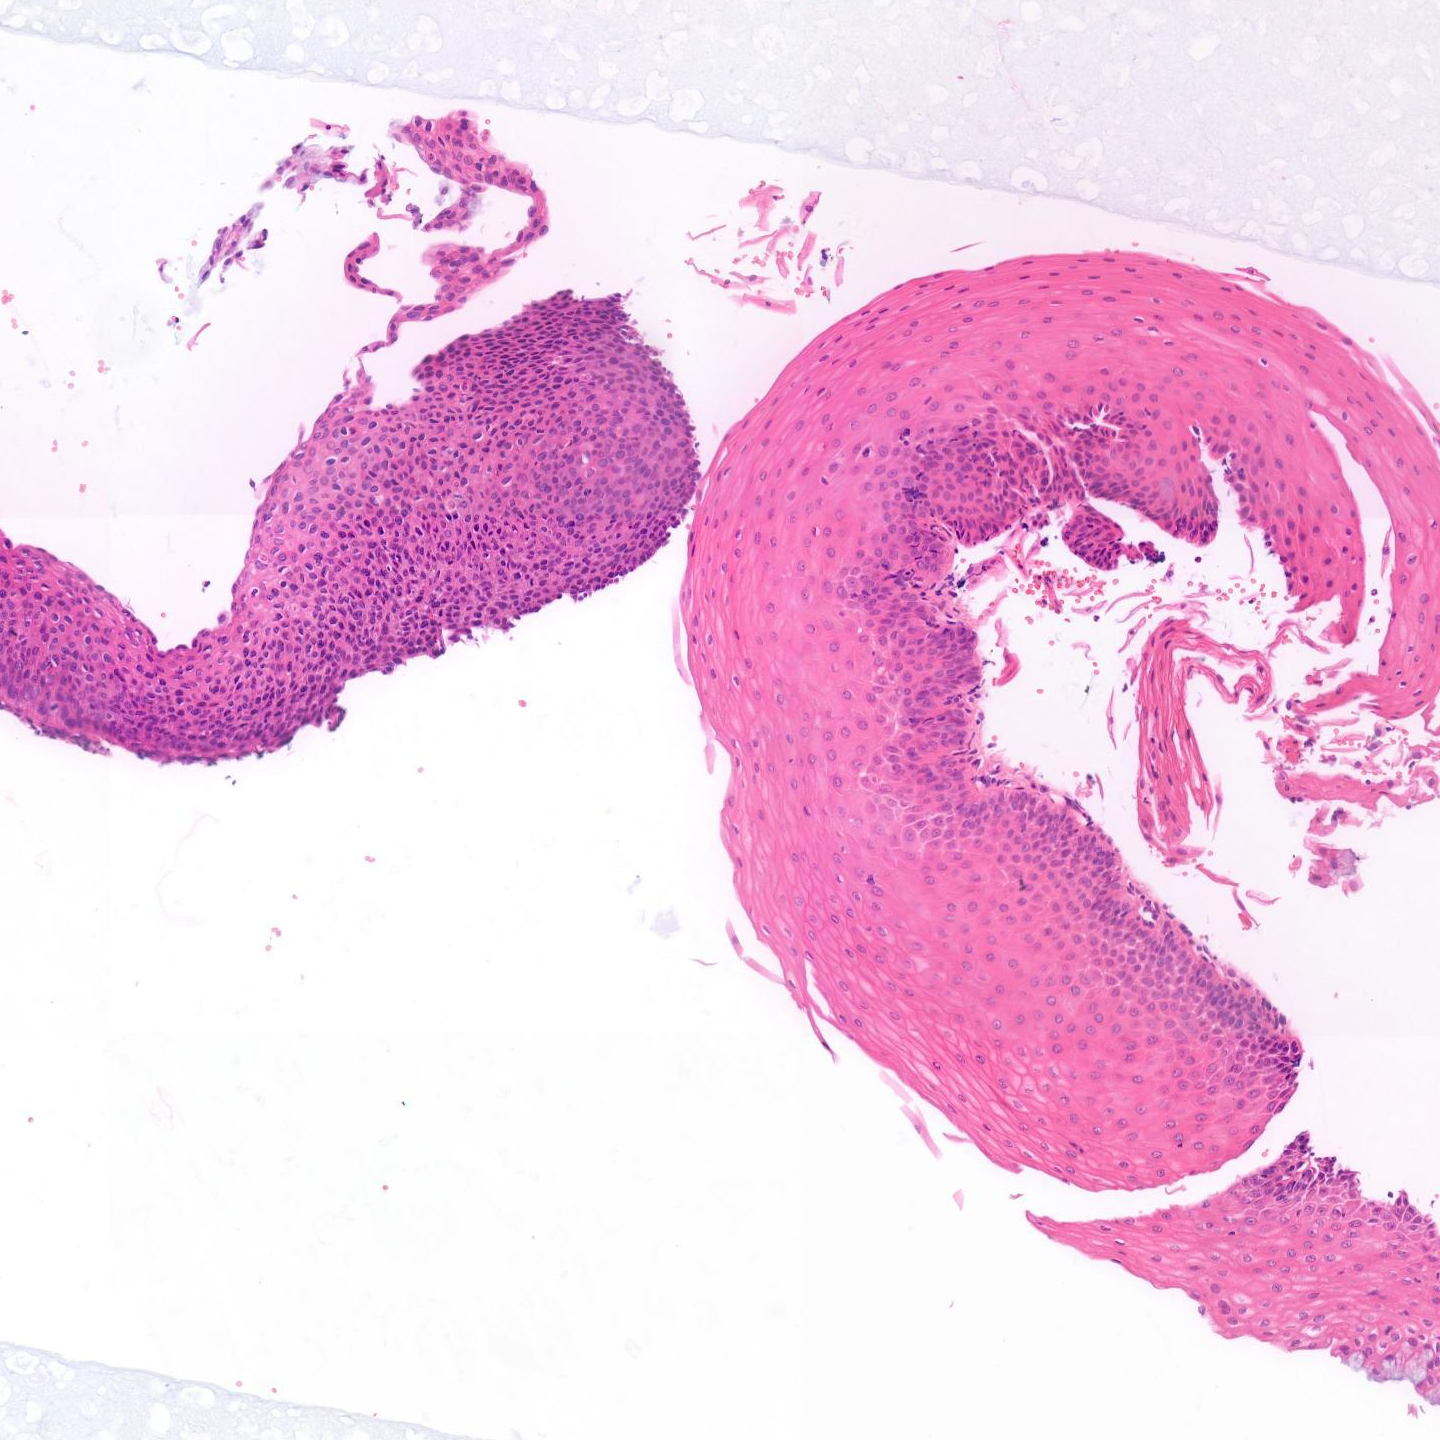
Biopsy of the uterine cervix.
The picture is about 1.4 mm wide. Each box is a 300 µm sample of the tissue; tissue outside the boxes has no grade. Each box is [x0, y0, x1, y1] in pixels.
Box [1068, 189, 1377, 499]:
Benign (normal or subnormal).
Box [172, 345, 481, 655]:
High-grade squamous intraepithelial lesion.
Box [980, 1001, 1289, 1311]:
Benign (normal or subnormal).
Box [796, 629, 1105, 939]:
Benign (normal or subnormal).